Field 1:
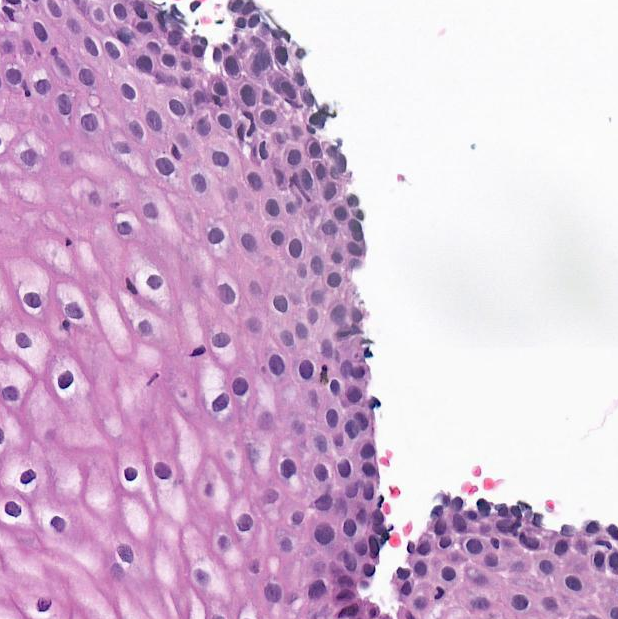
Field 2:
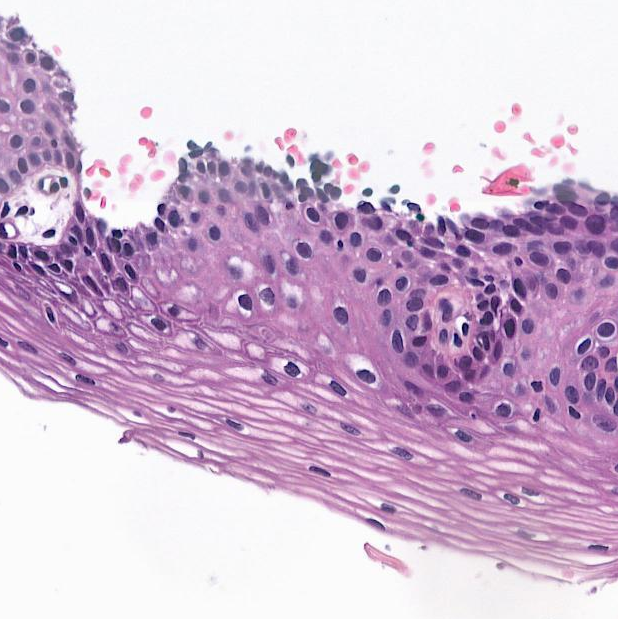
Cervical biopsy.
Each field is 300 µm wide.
Field 1: benign (normal or subnormal).
Field 2: benign (normal or subnormal).